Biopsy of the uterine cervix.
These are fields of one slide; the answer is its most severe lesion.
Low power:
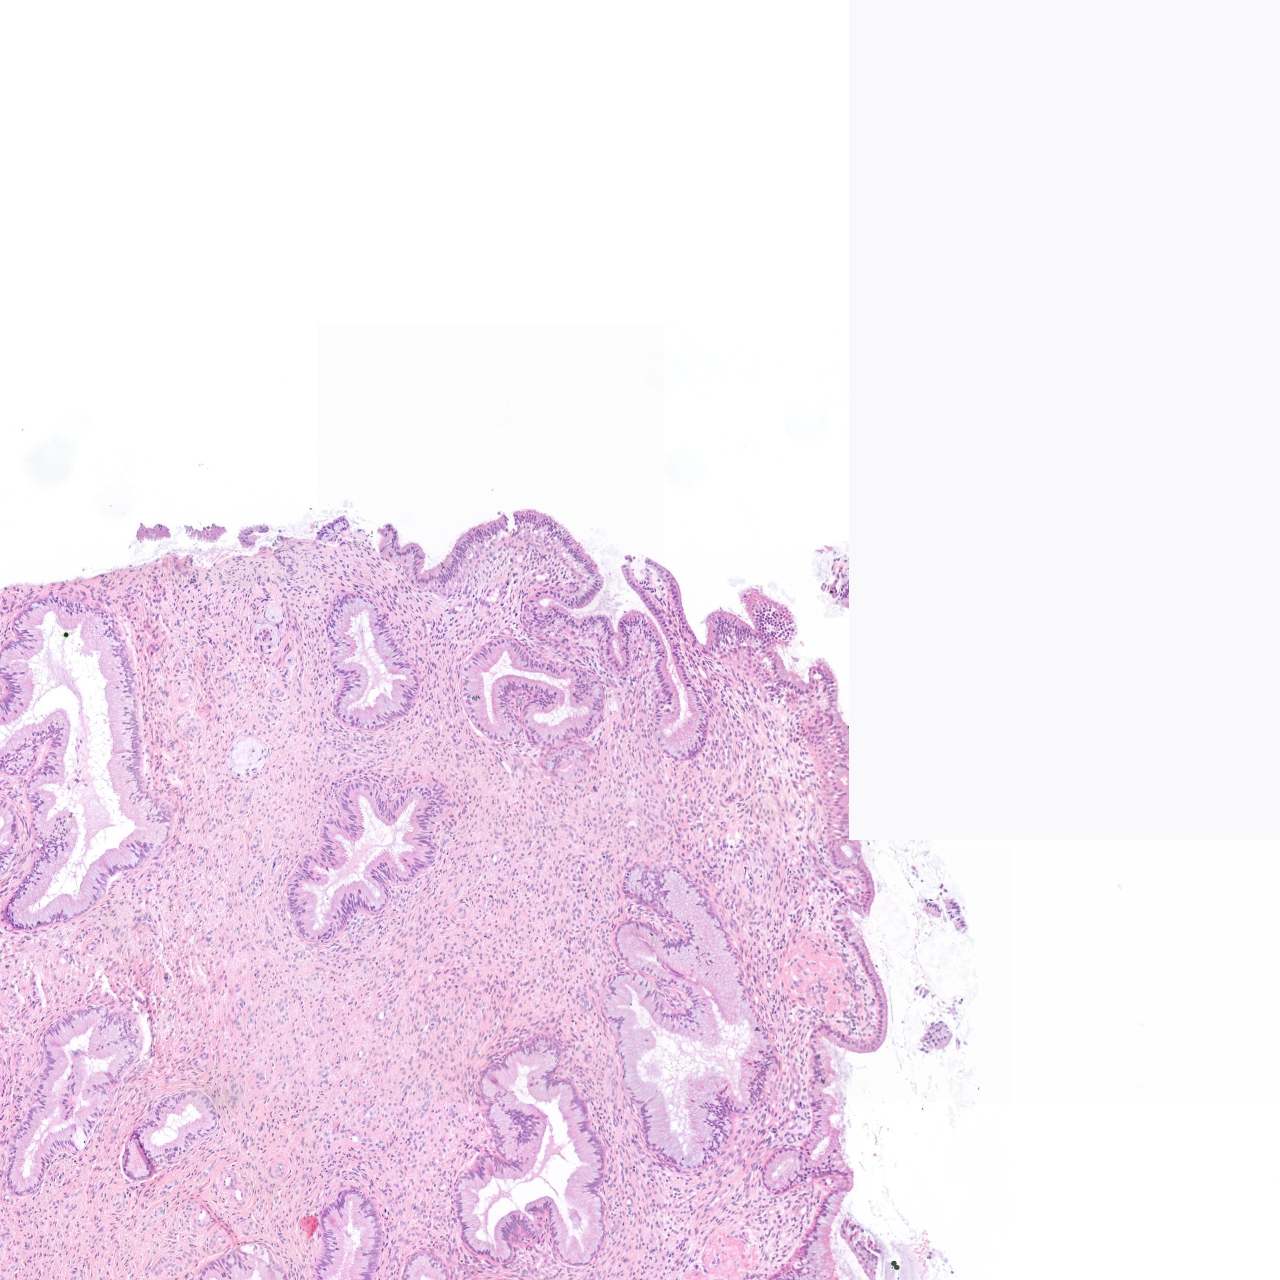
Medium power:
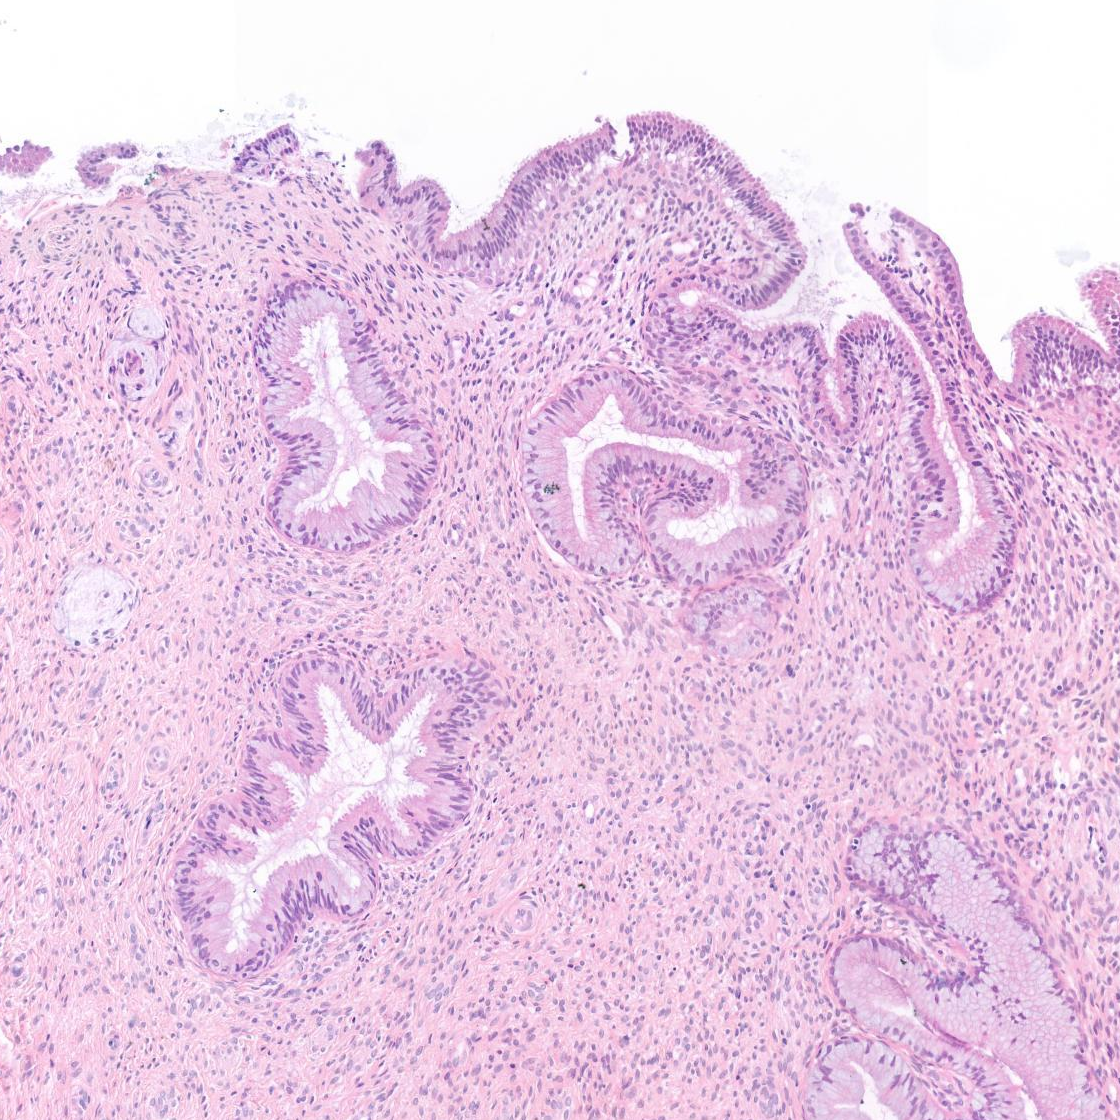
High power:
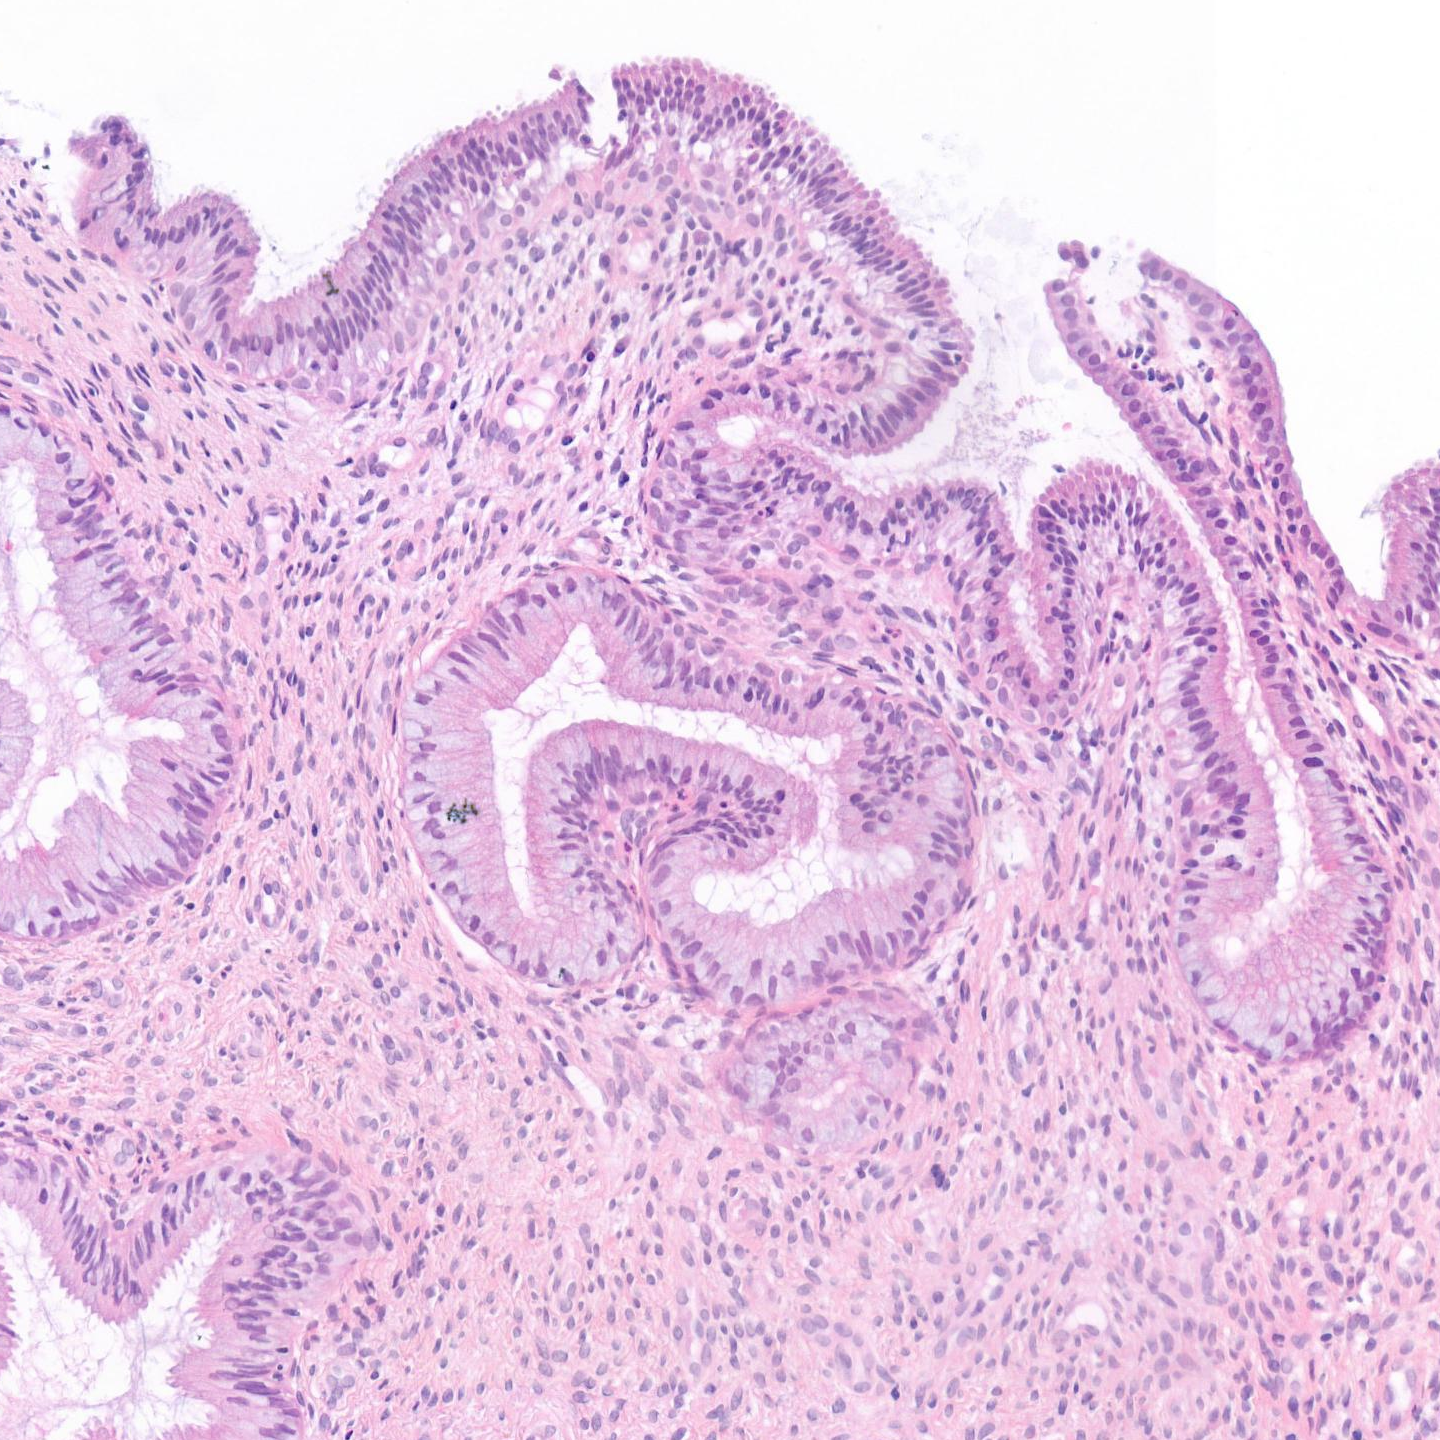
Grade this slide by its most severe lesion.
Benign.